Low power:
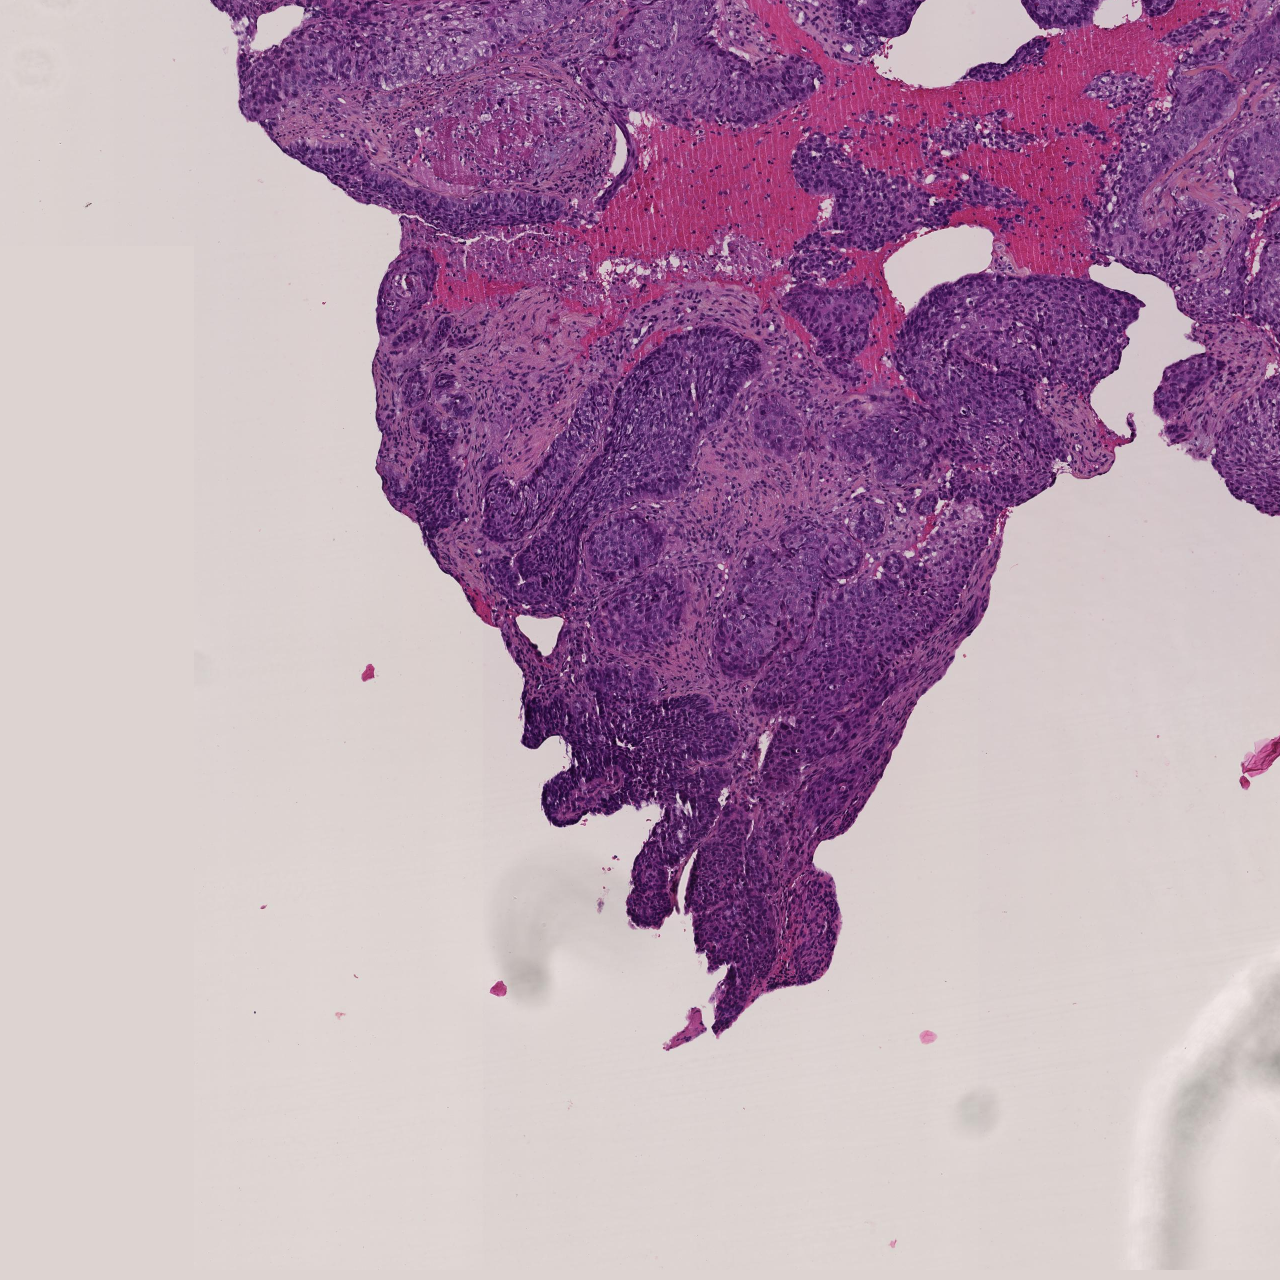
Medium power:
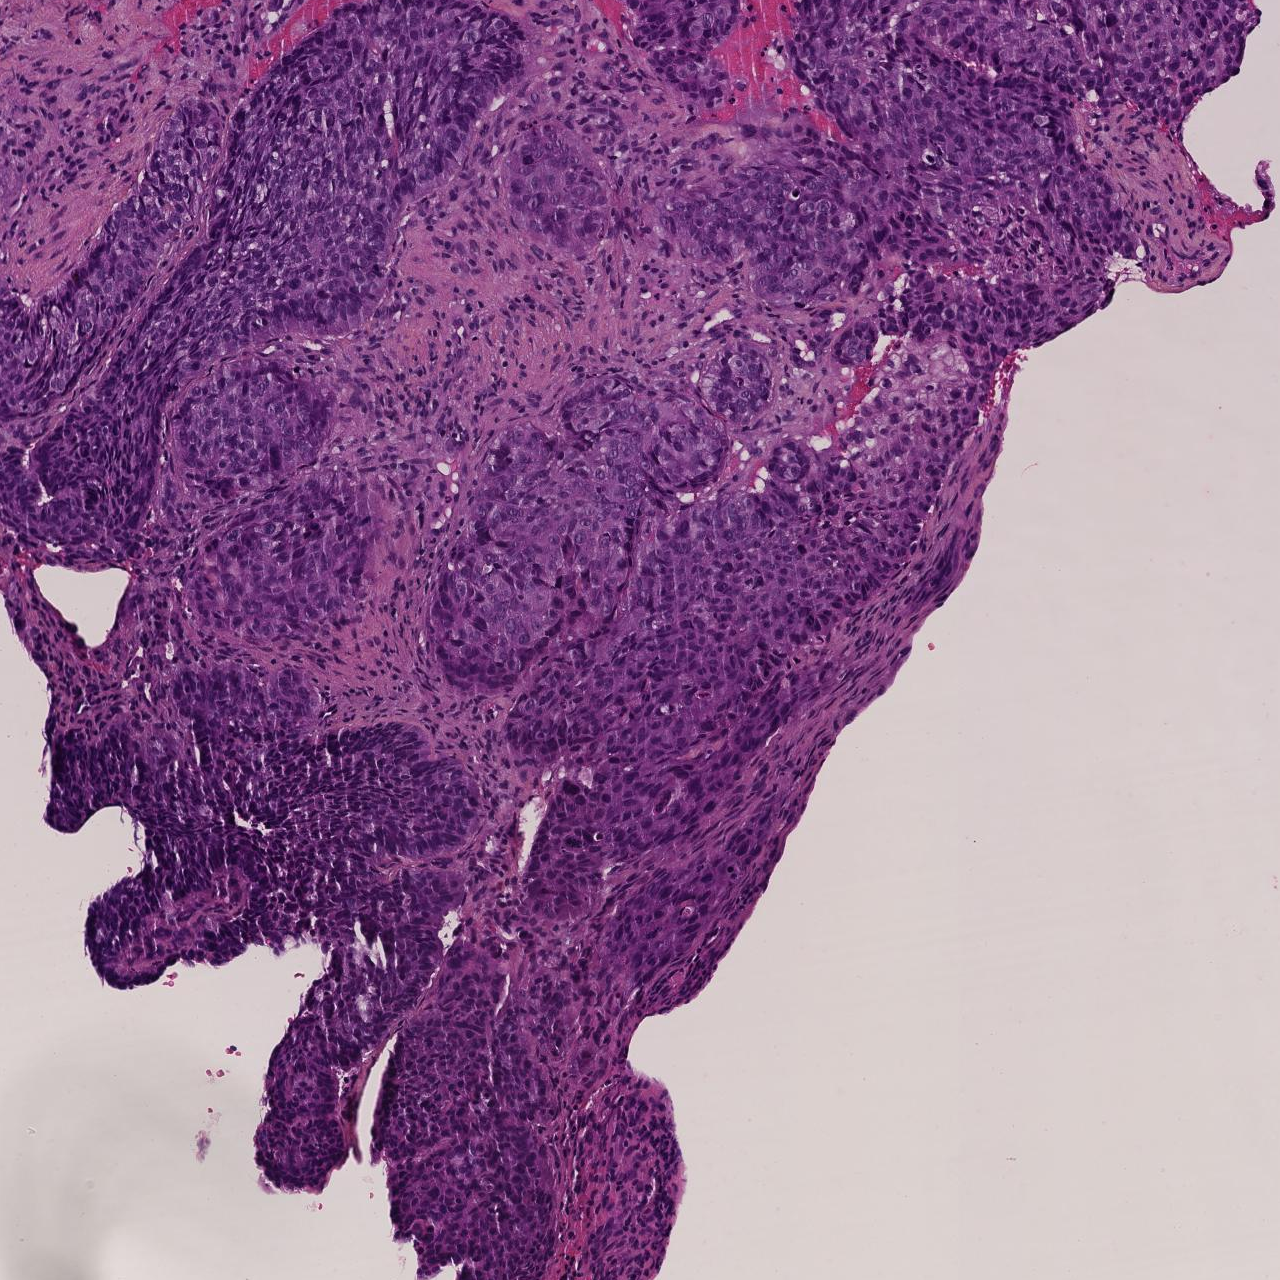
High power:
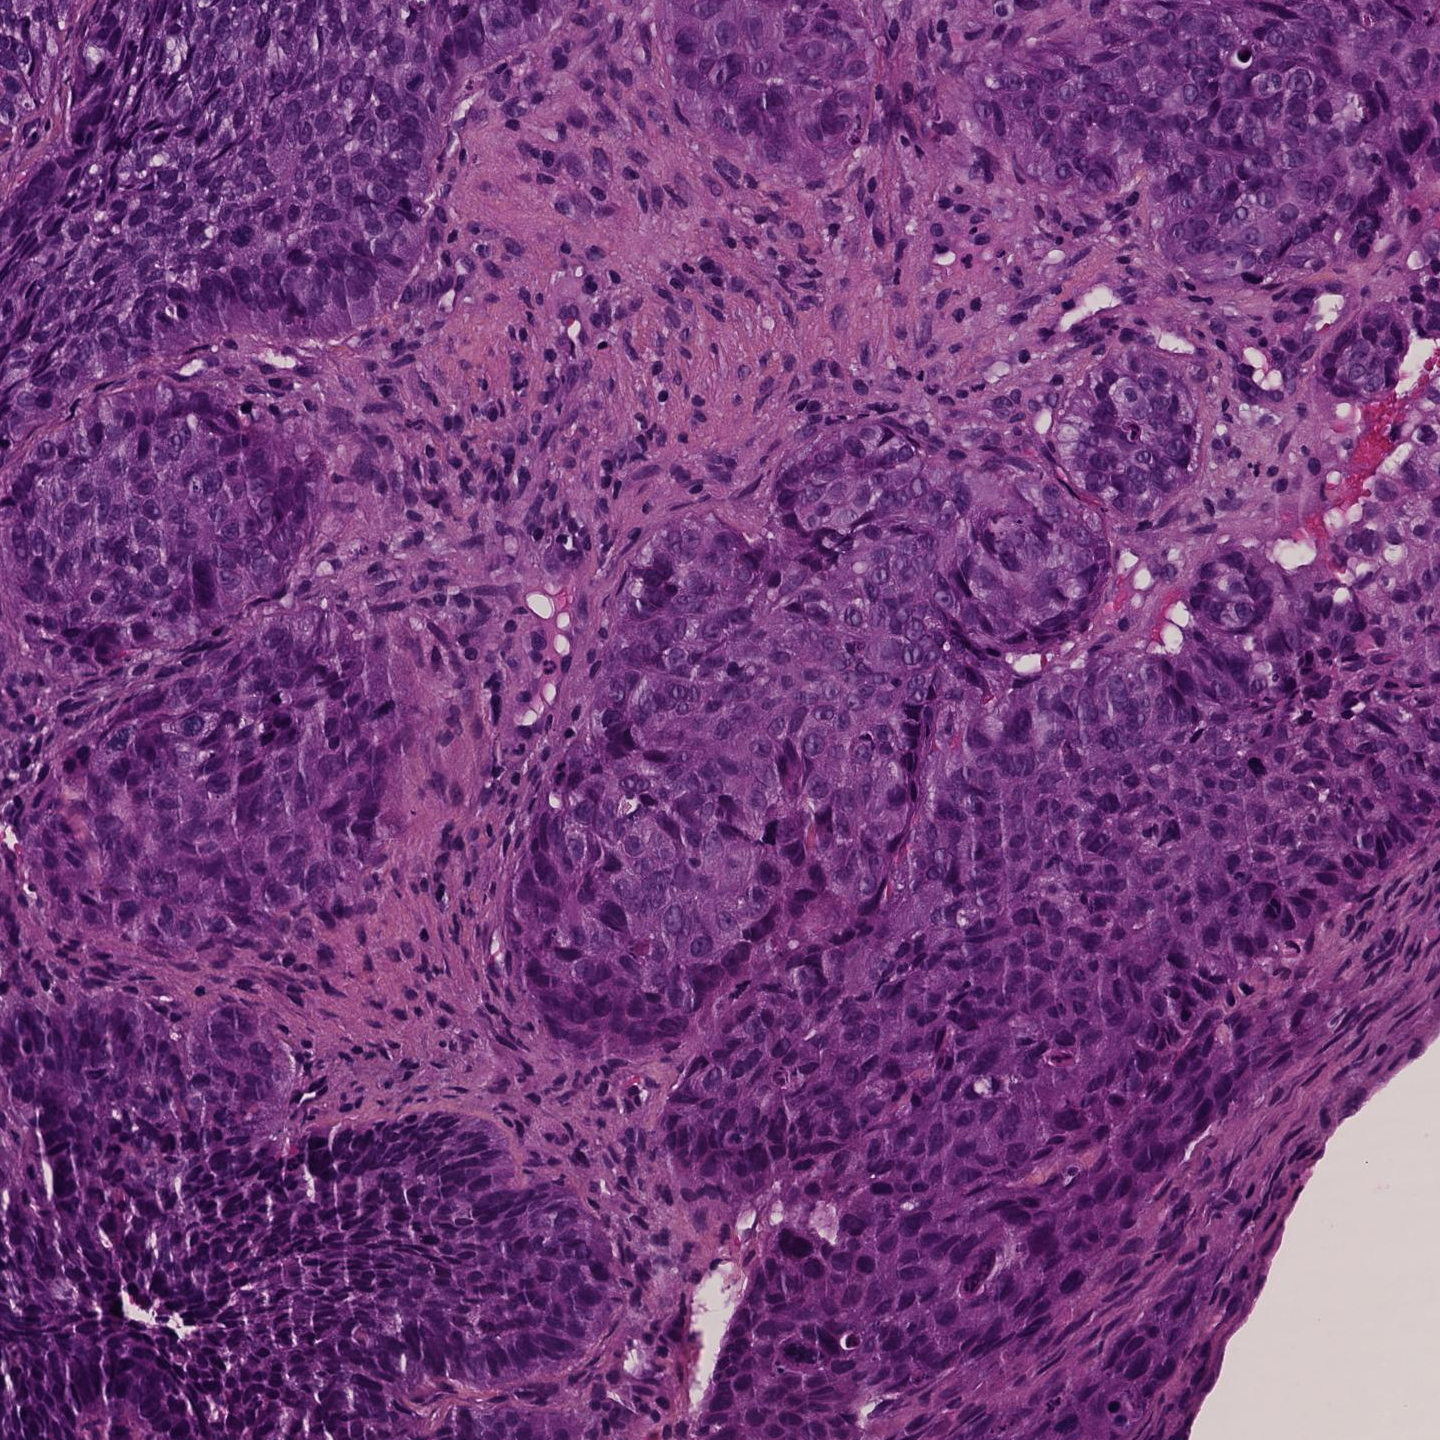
Biopsy of the uterine cervix.
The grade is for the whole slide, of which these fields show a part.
Slide grade: invasive squamous carcinoma.